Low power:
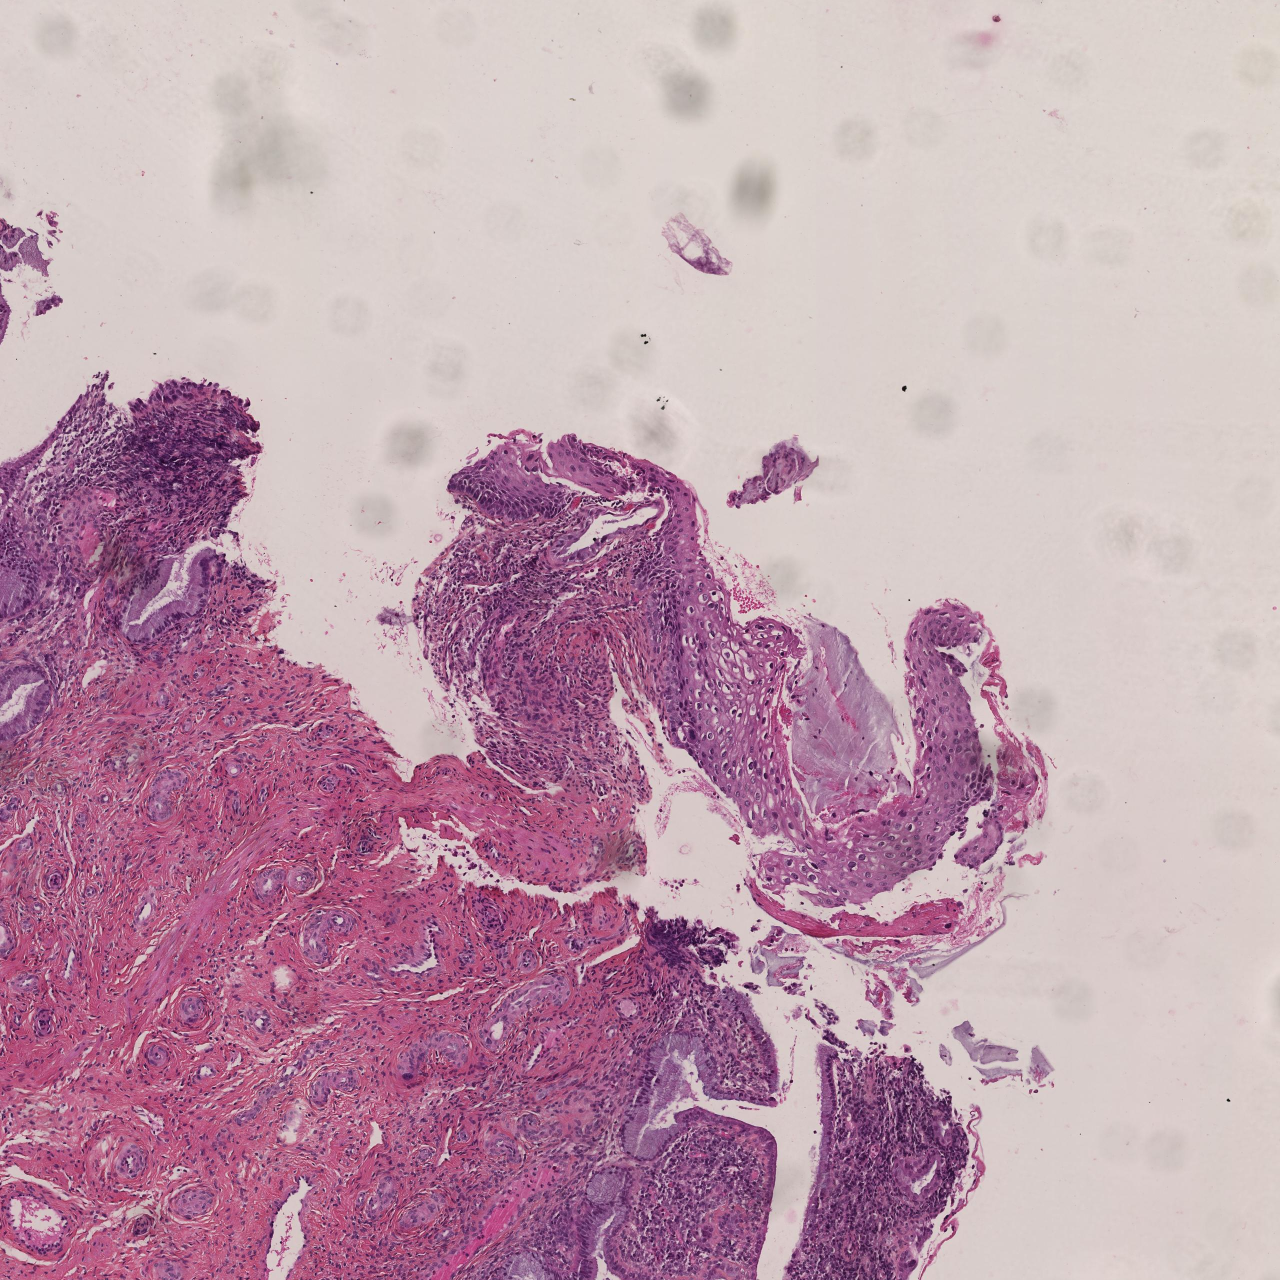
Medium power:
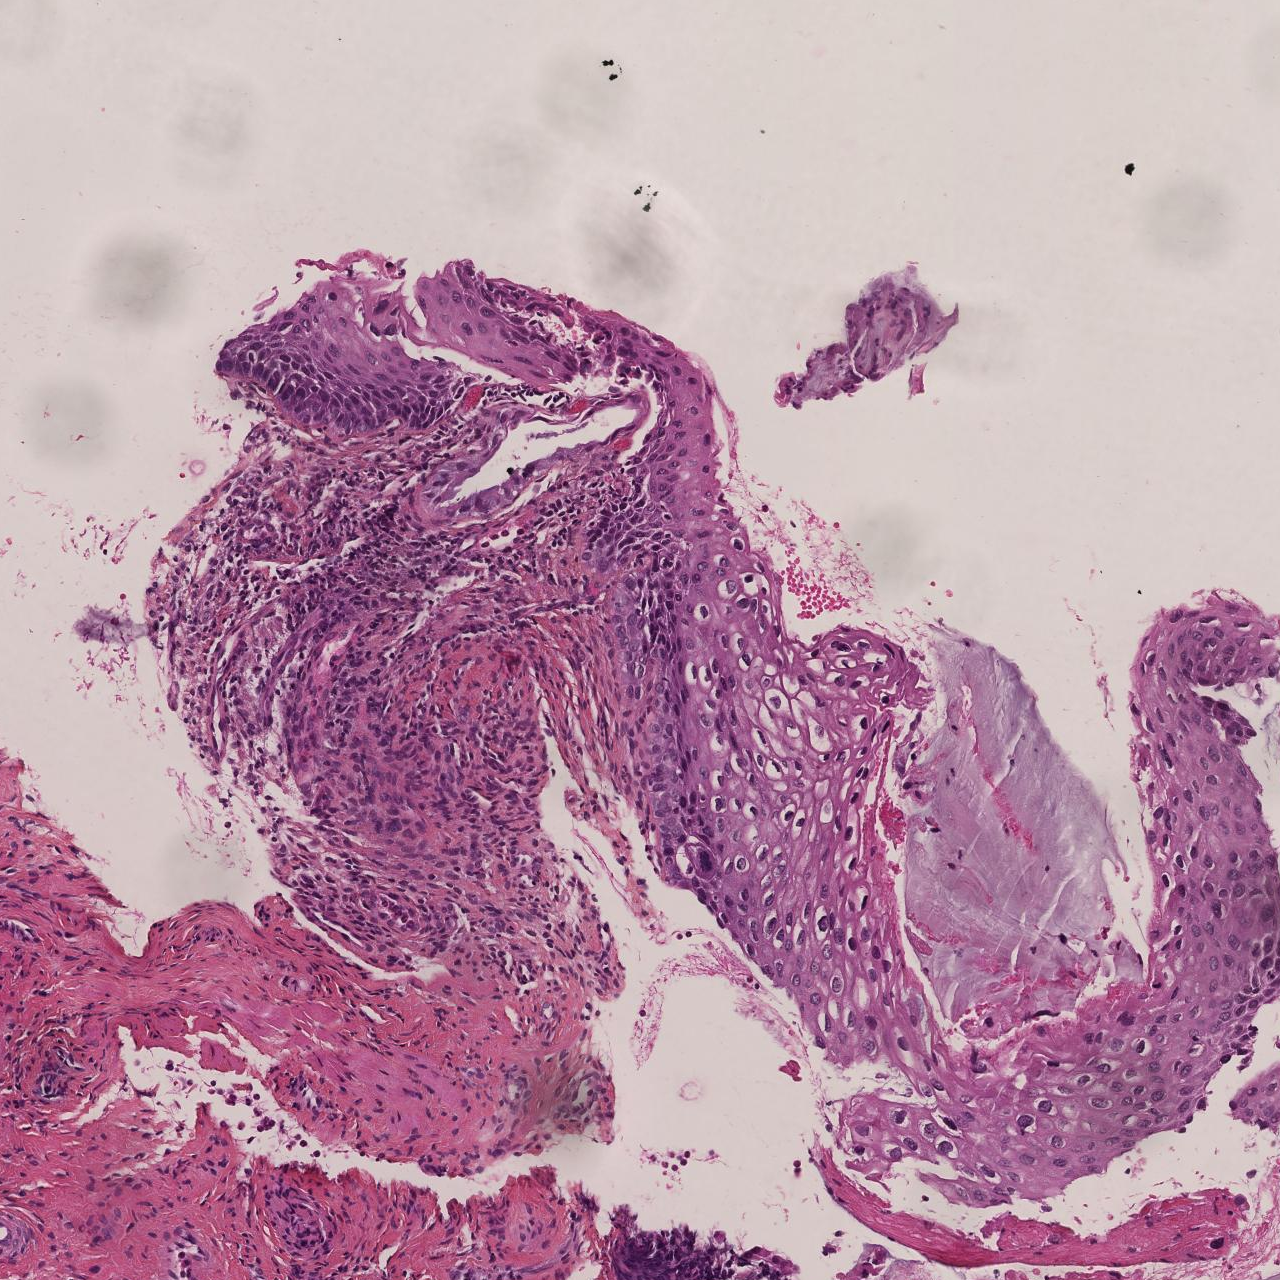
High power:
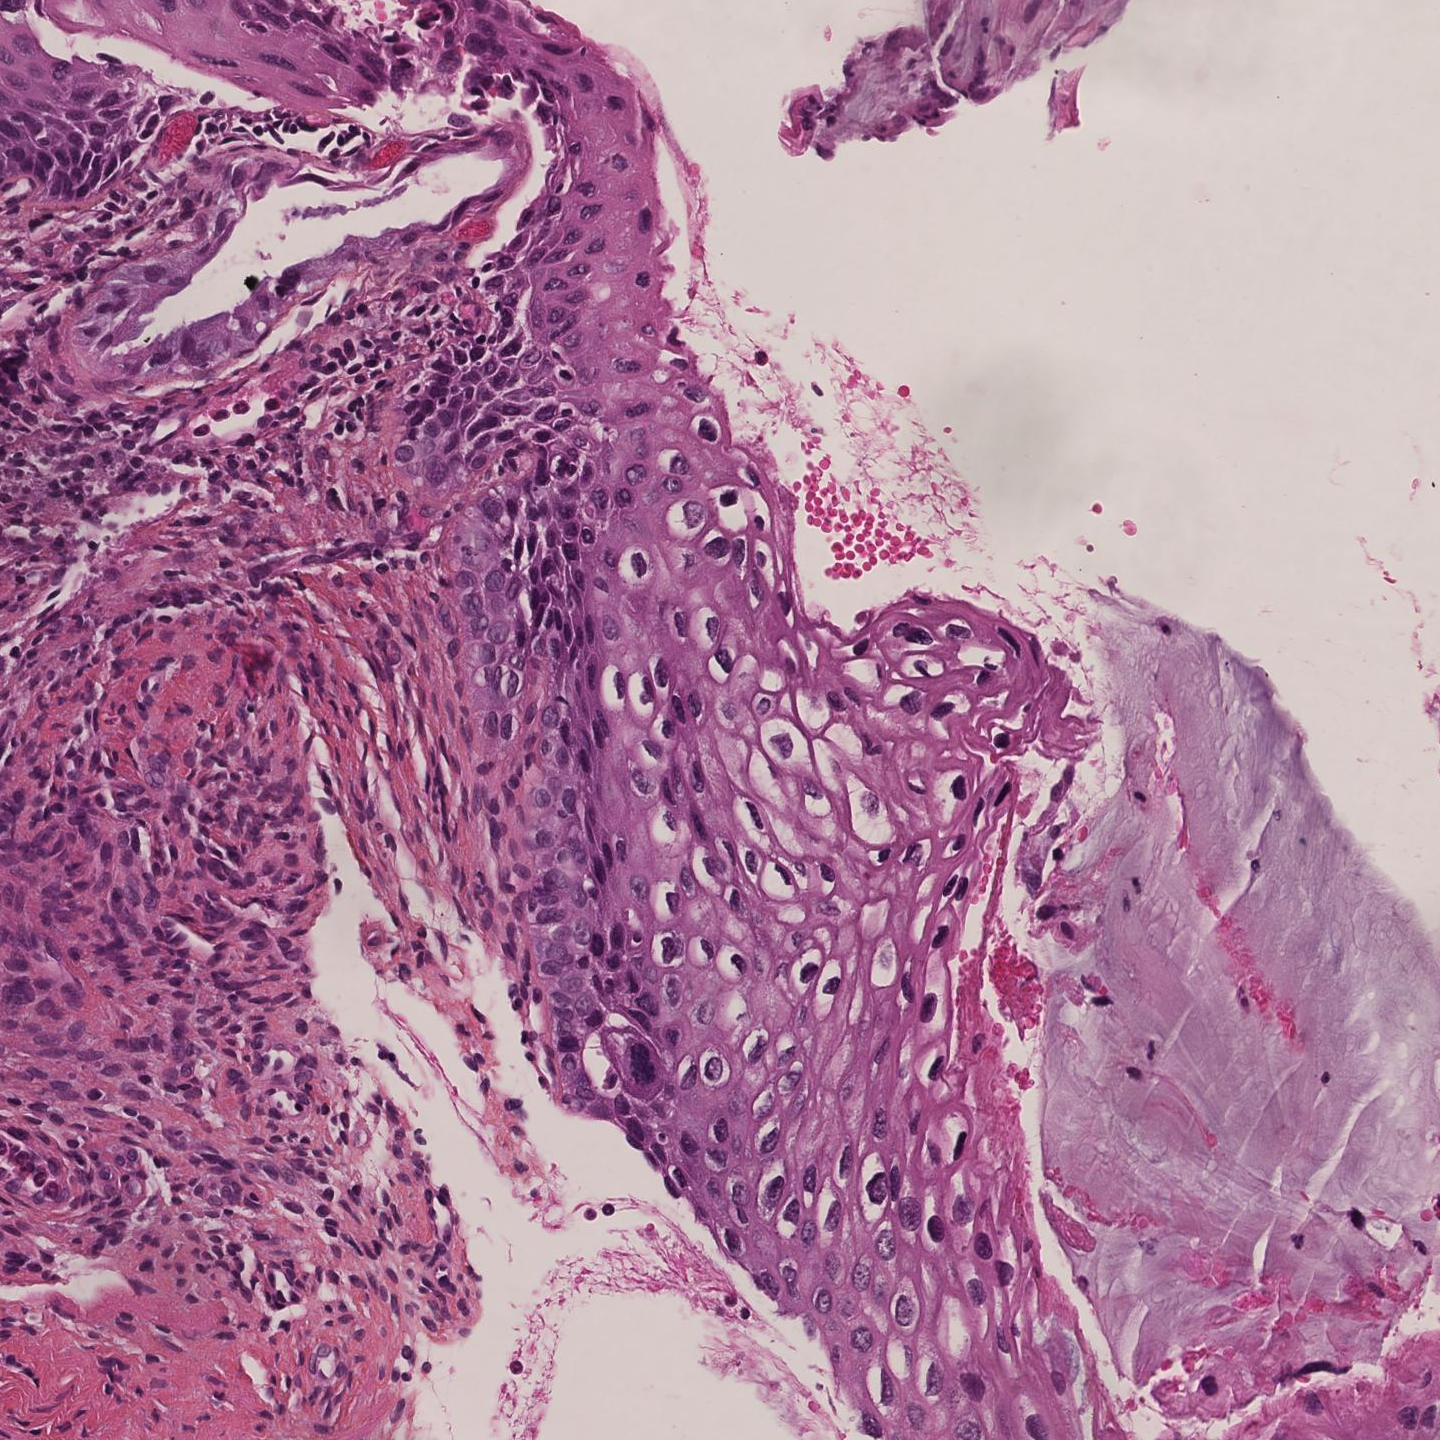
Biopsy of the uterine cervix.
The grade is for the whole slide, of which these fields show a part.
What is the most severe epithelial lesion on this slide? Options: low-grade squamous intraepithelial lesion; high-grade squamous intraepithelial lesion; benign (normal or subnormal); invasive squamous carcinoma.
Low-grade squamous intraepithelial lesion.